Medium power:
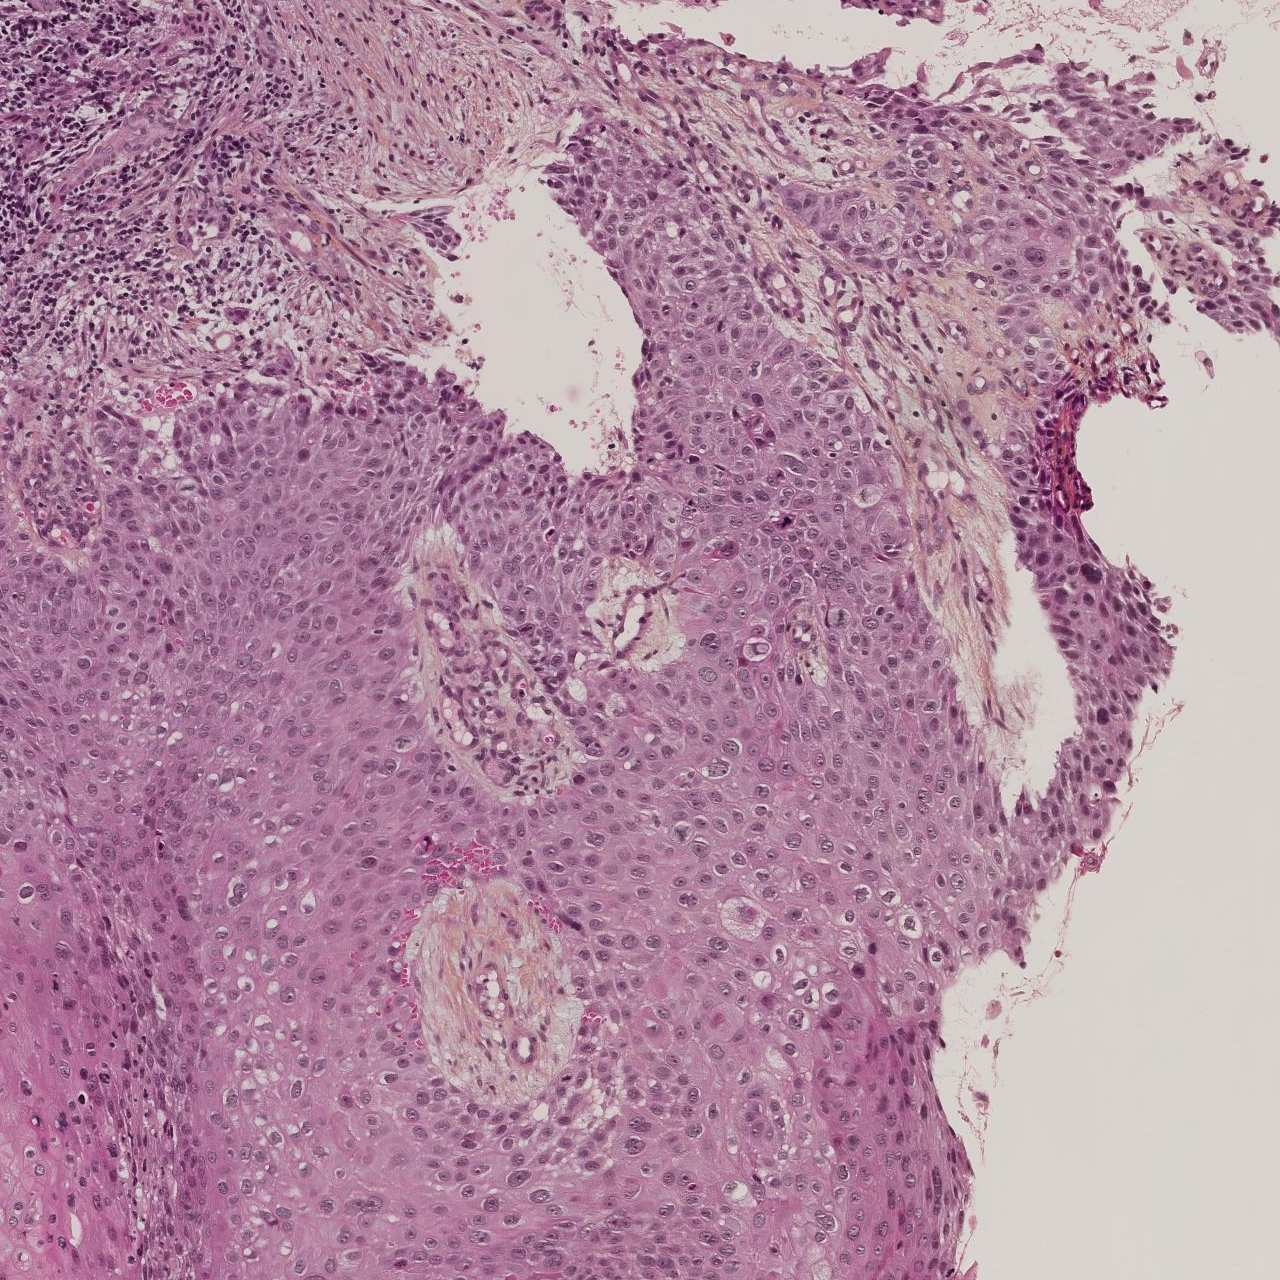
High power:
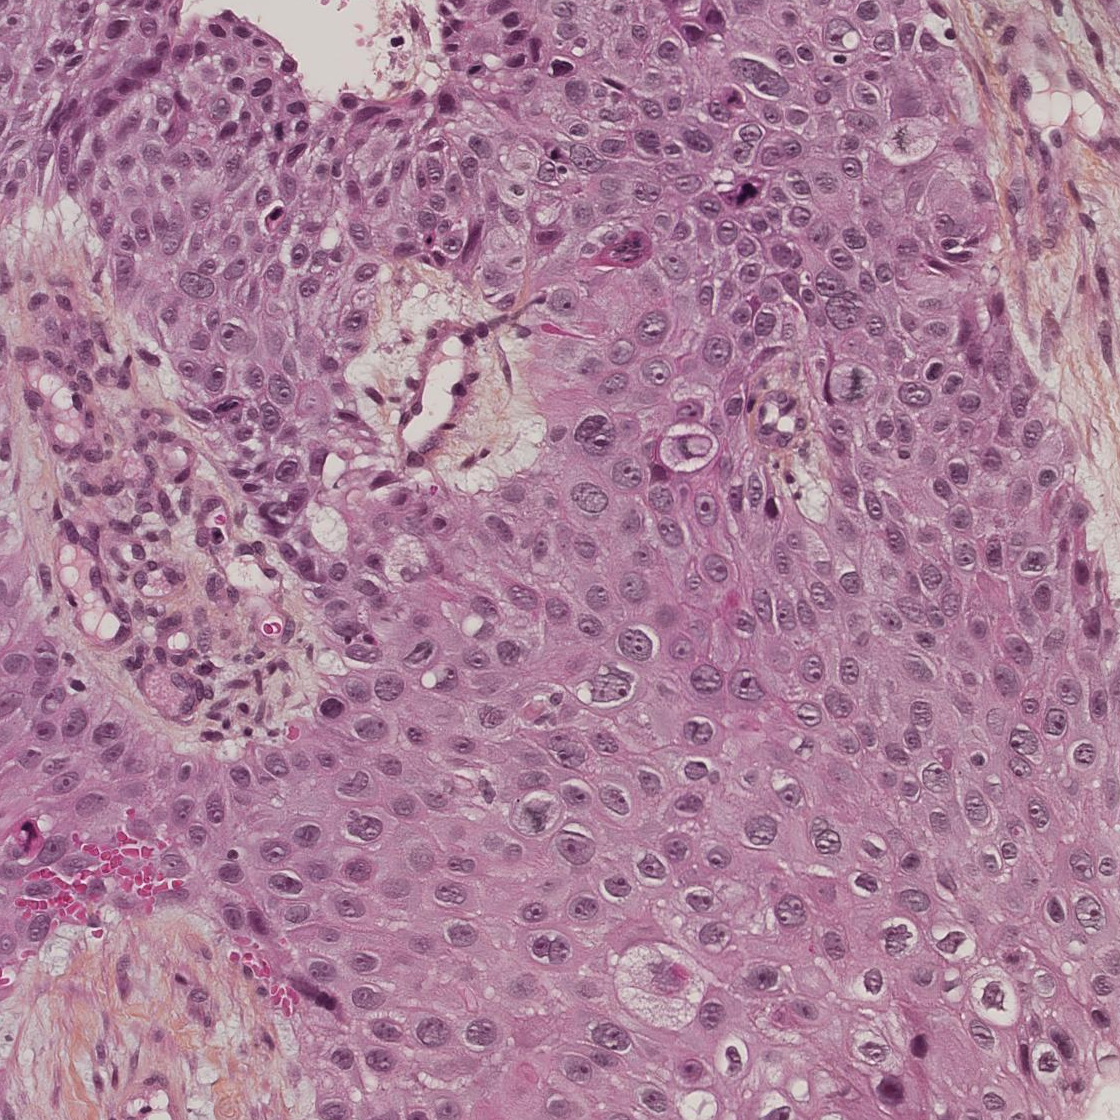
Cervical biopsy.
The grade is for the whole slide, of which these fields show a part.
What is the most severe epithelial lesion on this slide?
Invasive squamous carcinoma.